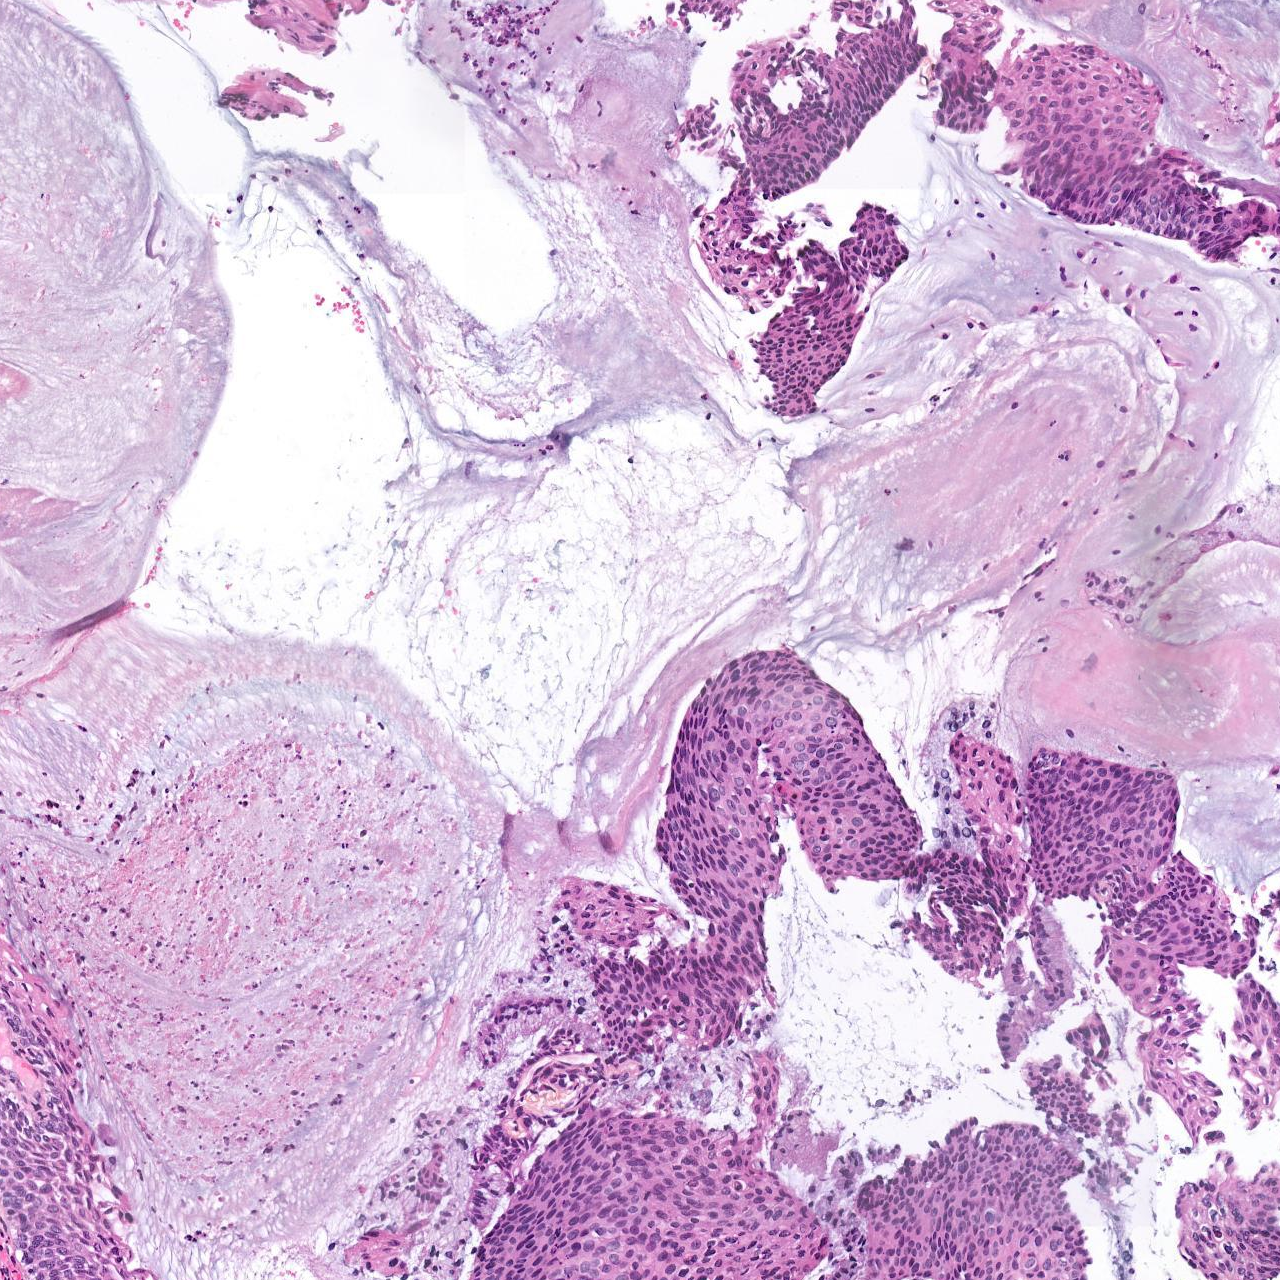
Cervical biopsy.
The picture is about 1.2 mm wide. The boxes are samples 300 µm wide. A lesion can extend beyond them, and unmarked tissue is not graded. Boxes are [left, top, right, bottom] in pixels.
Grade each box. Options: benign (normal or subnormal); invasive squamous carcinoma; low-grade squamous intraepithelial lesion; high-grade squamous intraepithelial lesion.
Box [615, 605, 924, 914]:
High-grade squamous intraepithelial lesion.